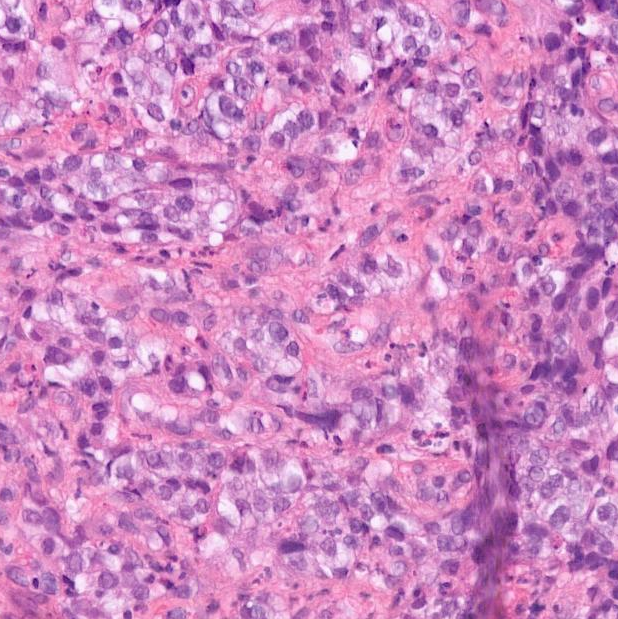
Cervical biopsy.
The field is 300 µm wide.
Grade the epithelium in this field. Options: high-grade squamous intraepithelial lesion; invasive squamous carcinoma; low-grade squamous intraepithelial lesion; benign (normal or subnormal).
Invasive squamous carcinoma.